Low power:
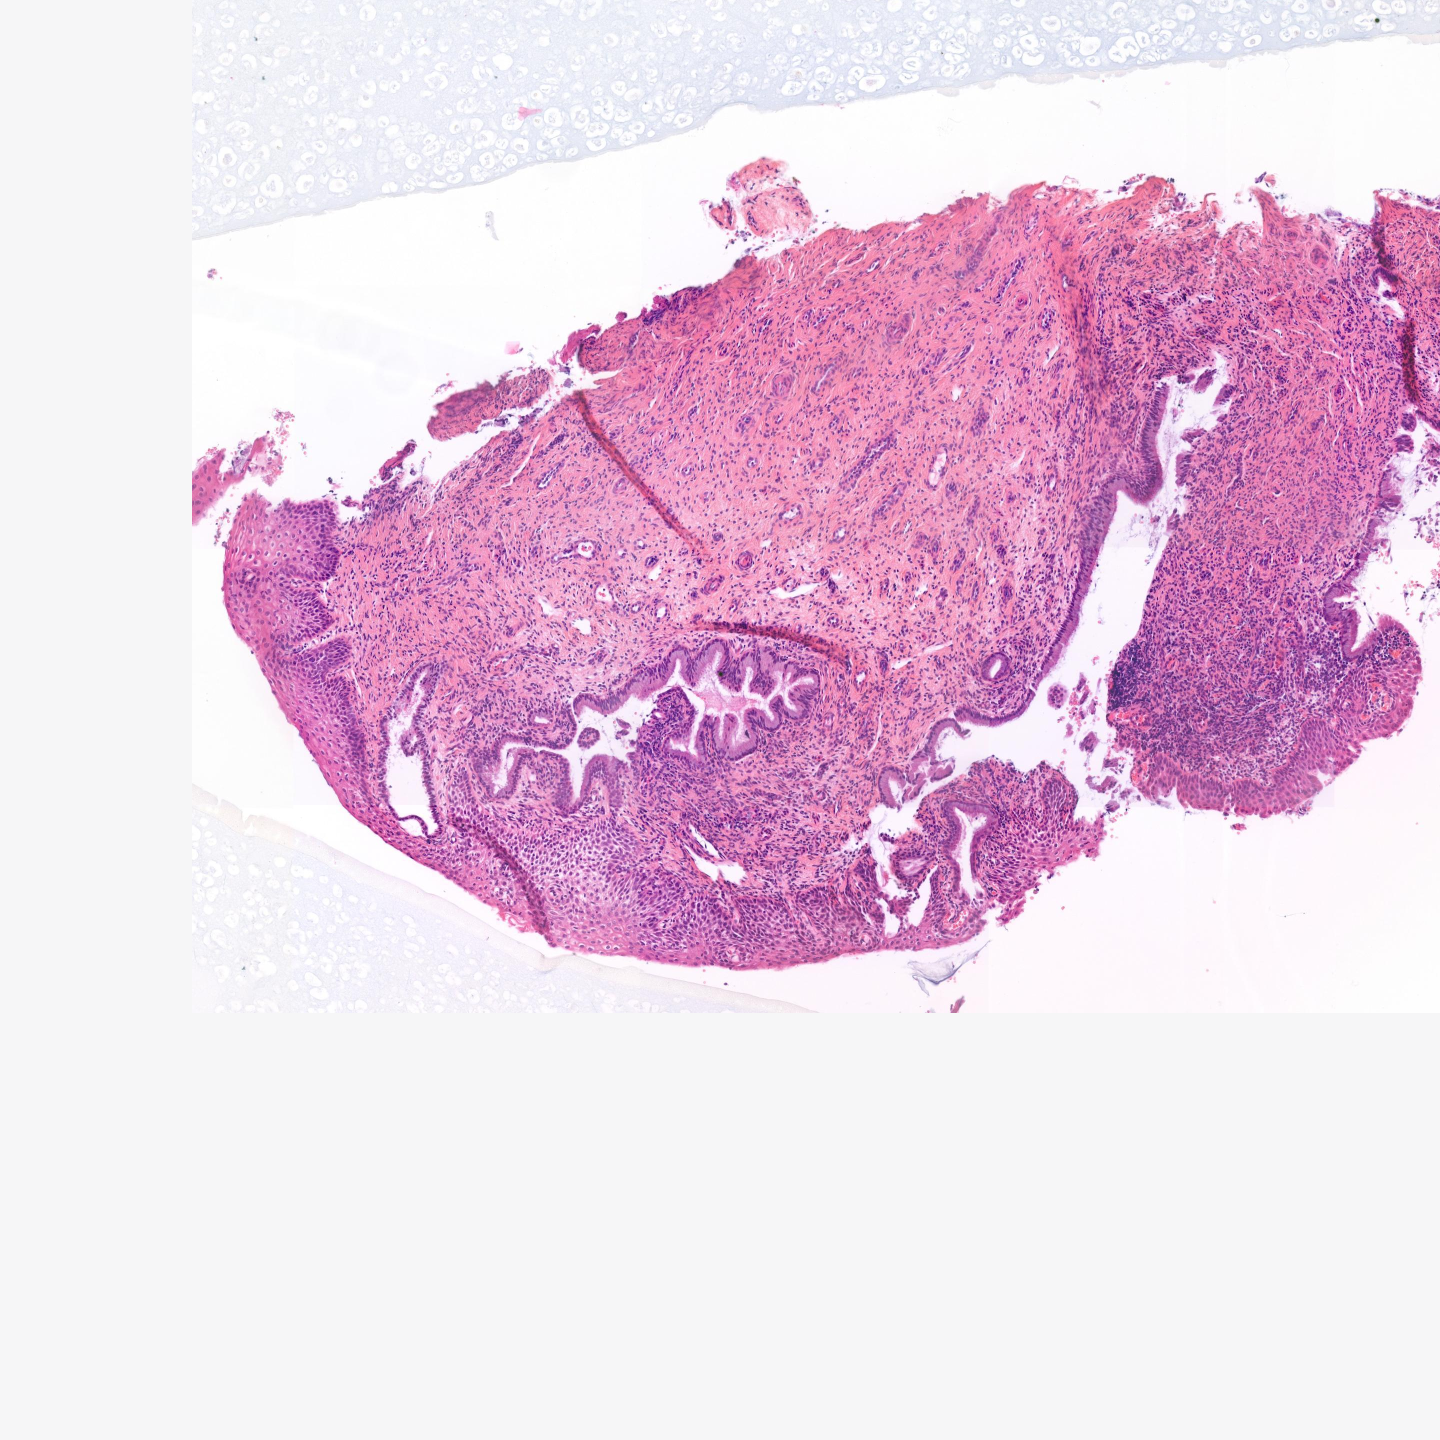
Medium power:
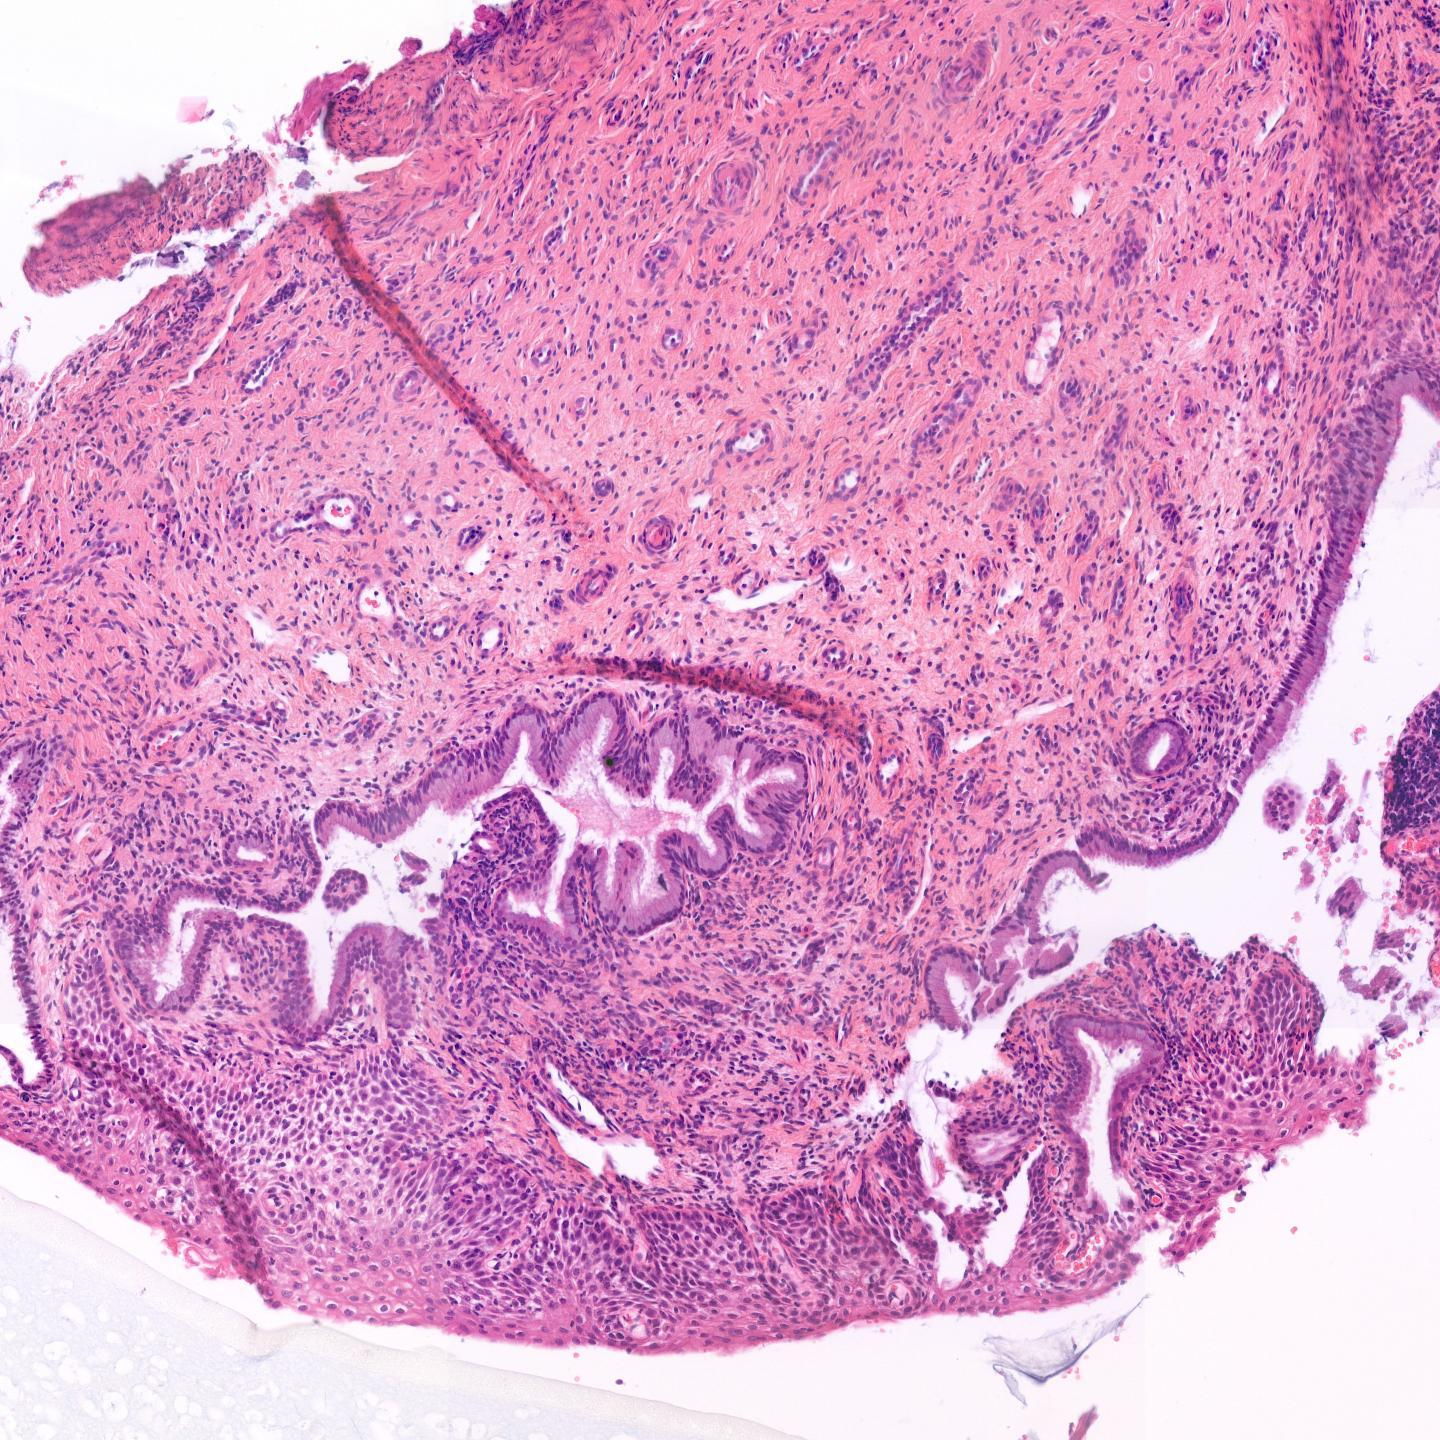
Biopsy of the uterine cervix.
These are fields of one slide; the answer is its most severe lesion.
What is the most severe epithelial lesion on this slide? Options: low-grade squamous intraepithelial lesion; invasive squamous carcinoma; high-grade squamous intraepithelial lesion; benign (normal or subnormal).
Benign (normal or subnormal).